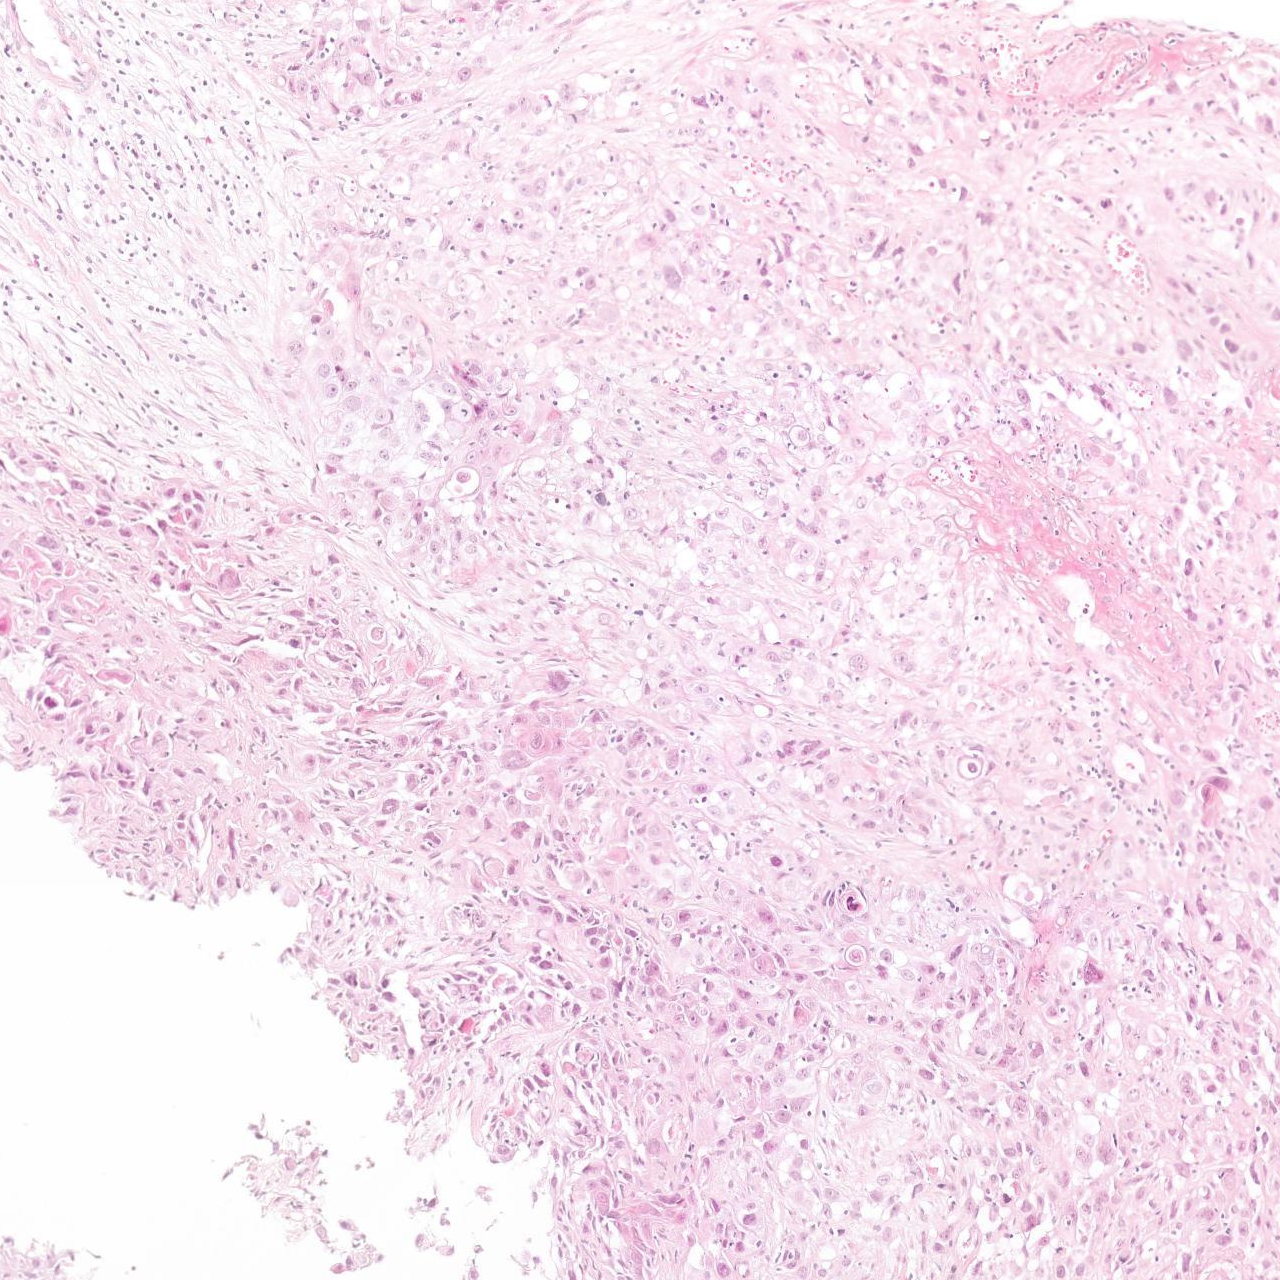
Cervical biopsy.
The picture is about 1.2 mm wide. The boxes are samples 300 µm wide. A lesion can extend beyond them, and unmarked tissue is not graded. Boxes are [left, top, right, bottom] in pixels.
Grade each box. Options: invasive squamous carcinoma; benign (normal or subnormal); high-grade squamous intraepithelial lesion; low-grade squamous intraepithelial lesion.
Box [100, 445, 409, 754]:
Invasive squamous carcinoma.
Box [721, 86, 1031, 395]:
Invasive squamous carcinoma.
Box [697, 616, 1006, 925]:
Invasive squamous carcinoma.